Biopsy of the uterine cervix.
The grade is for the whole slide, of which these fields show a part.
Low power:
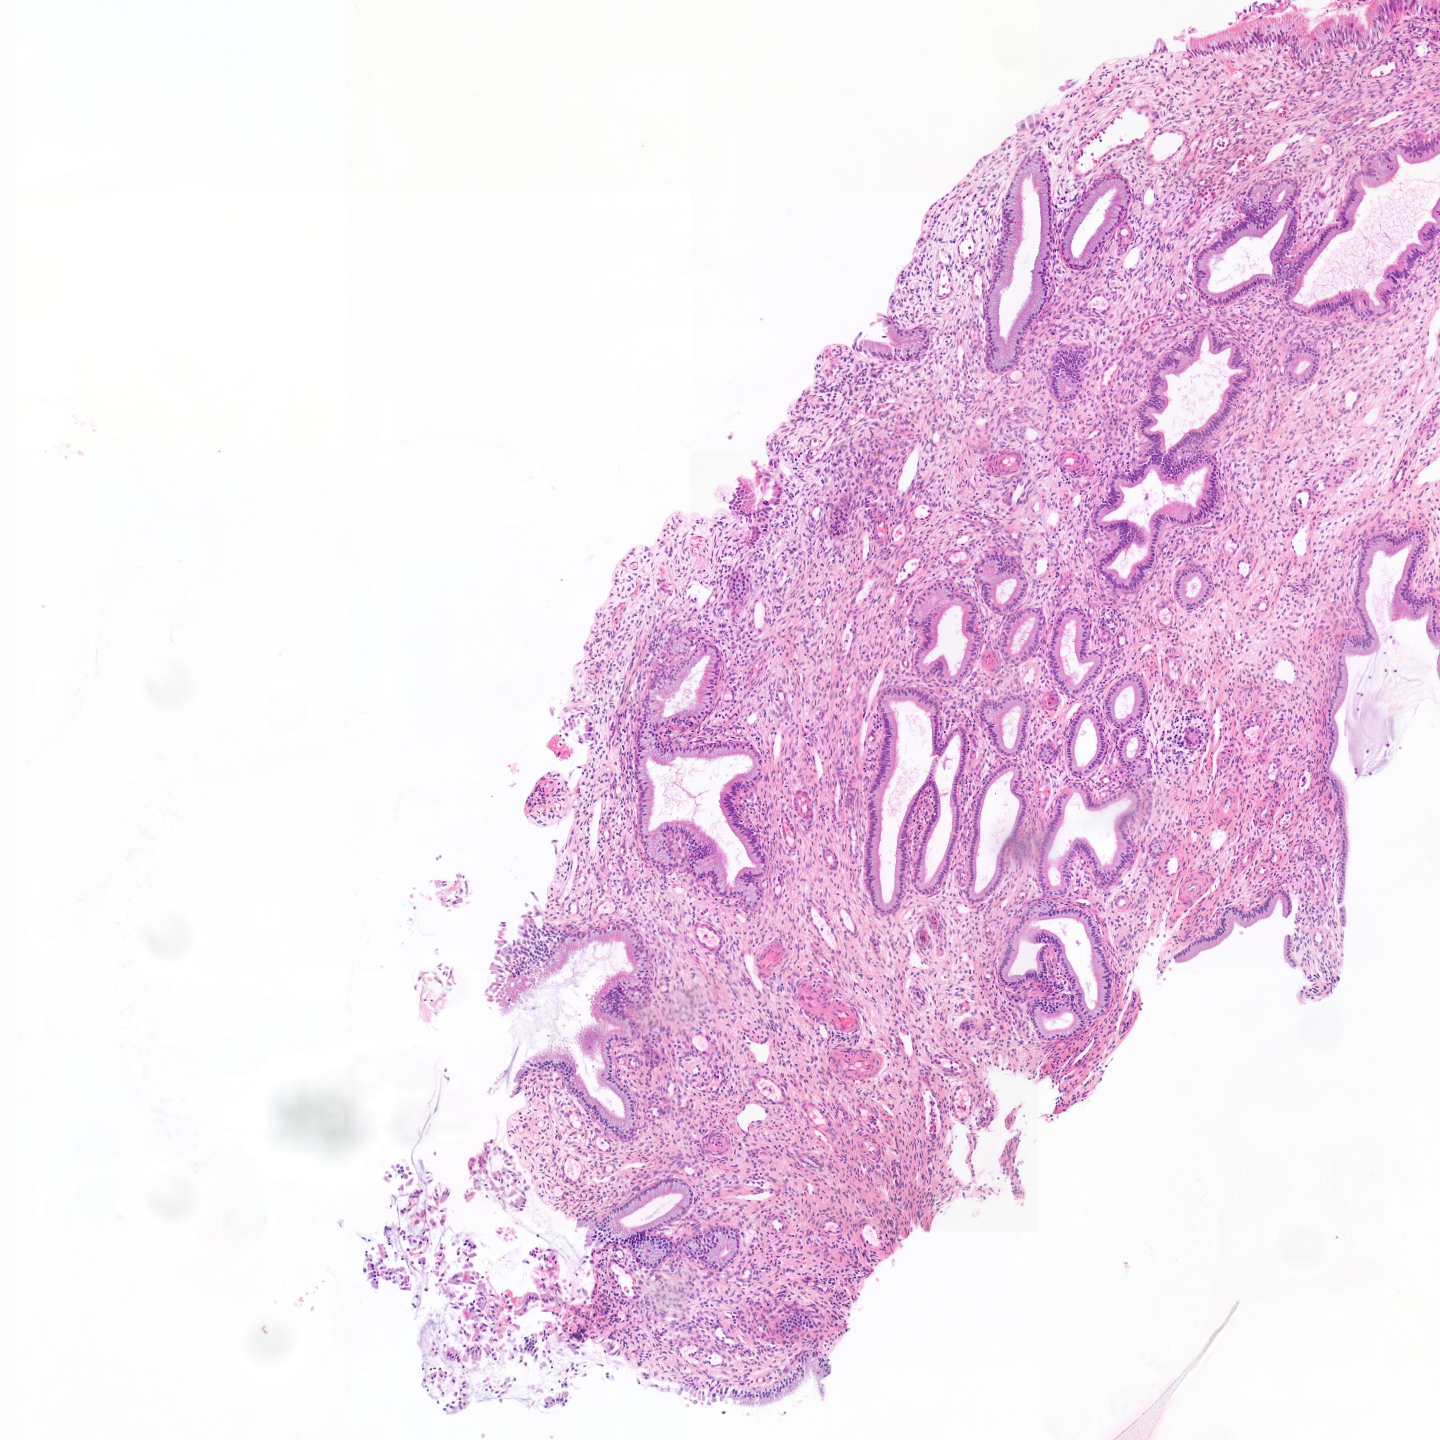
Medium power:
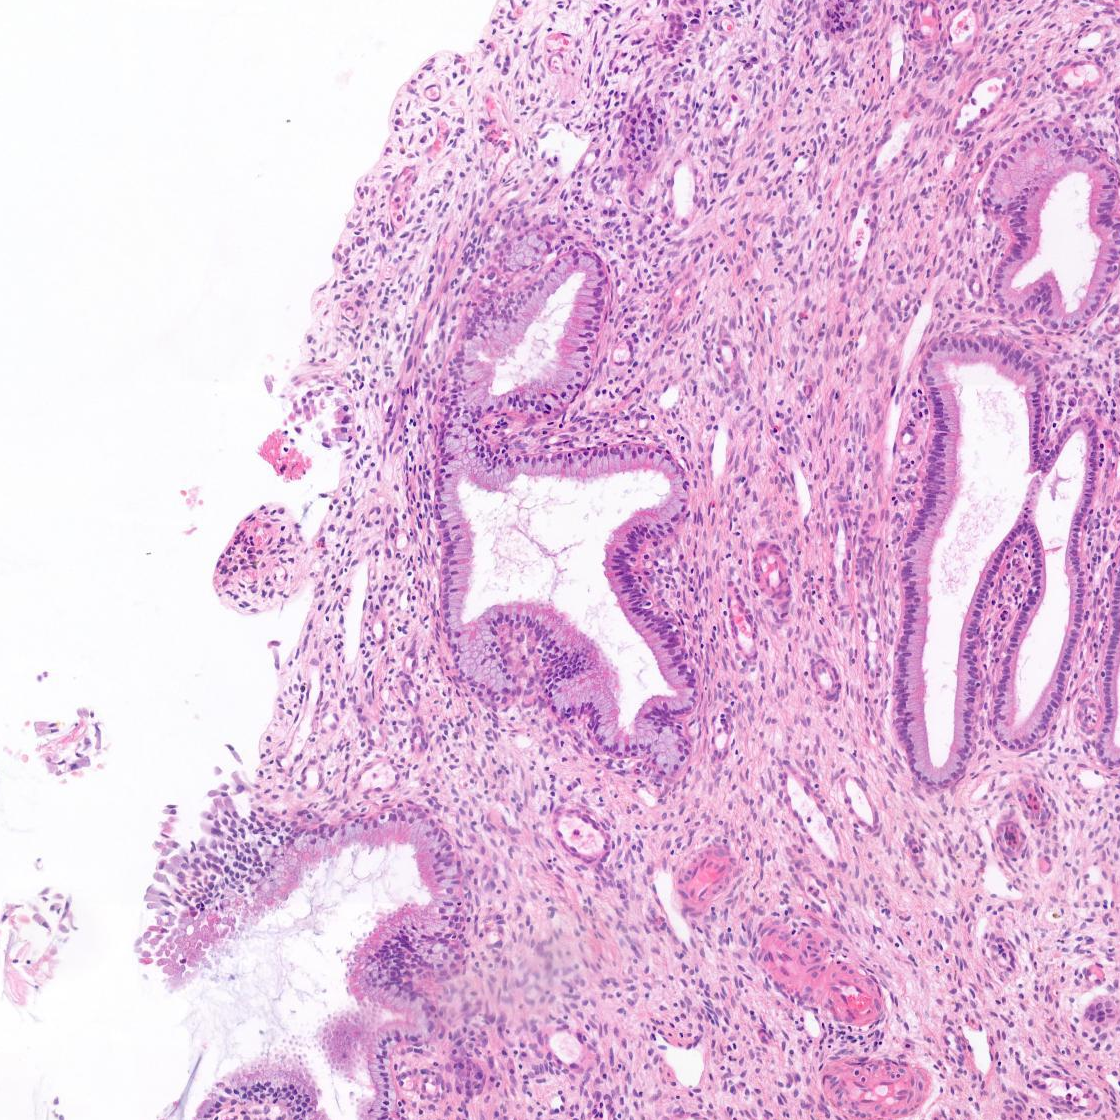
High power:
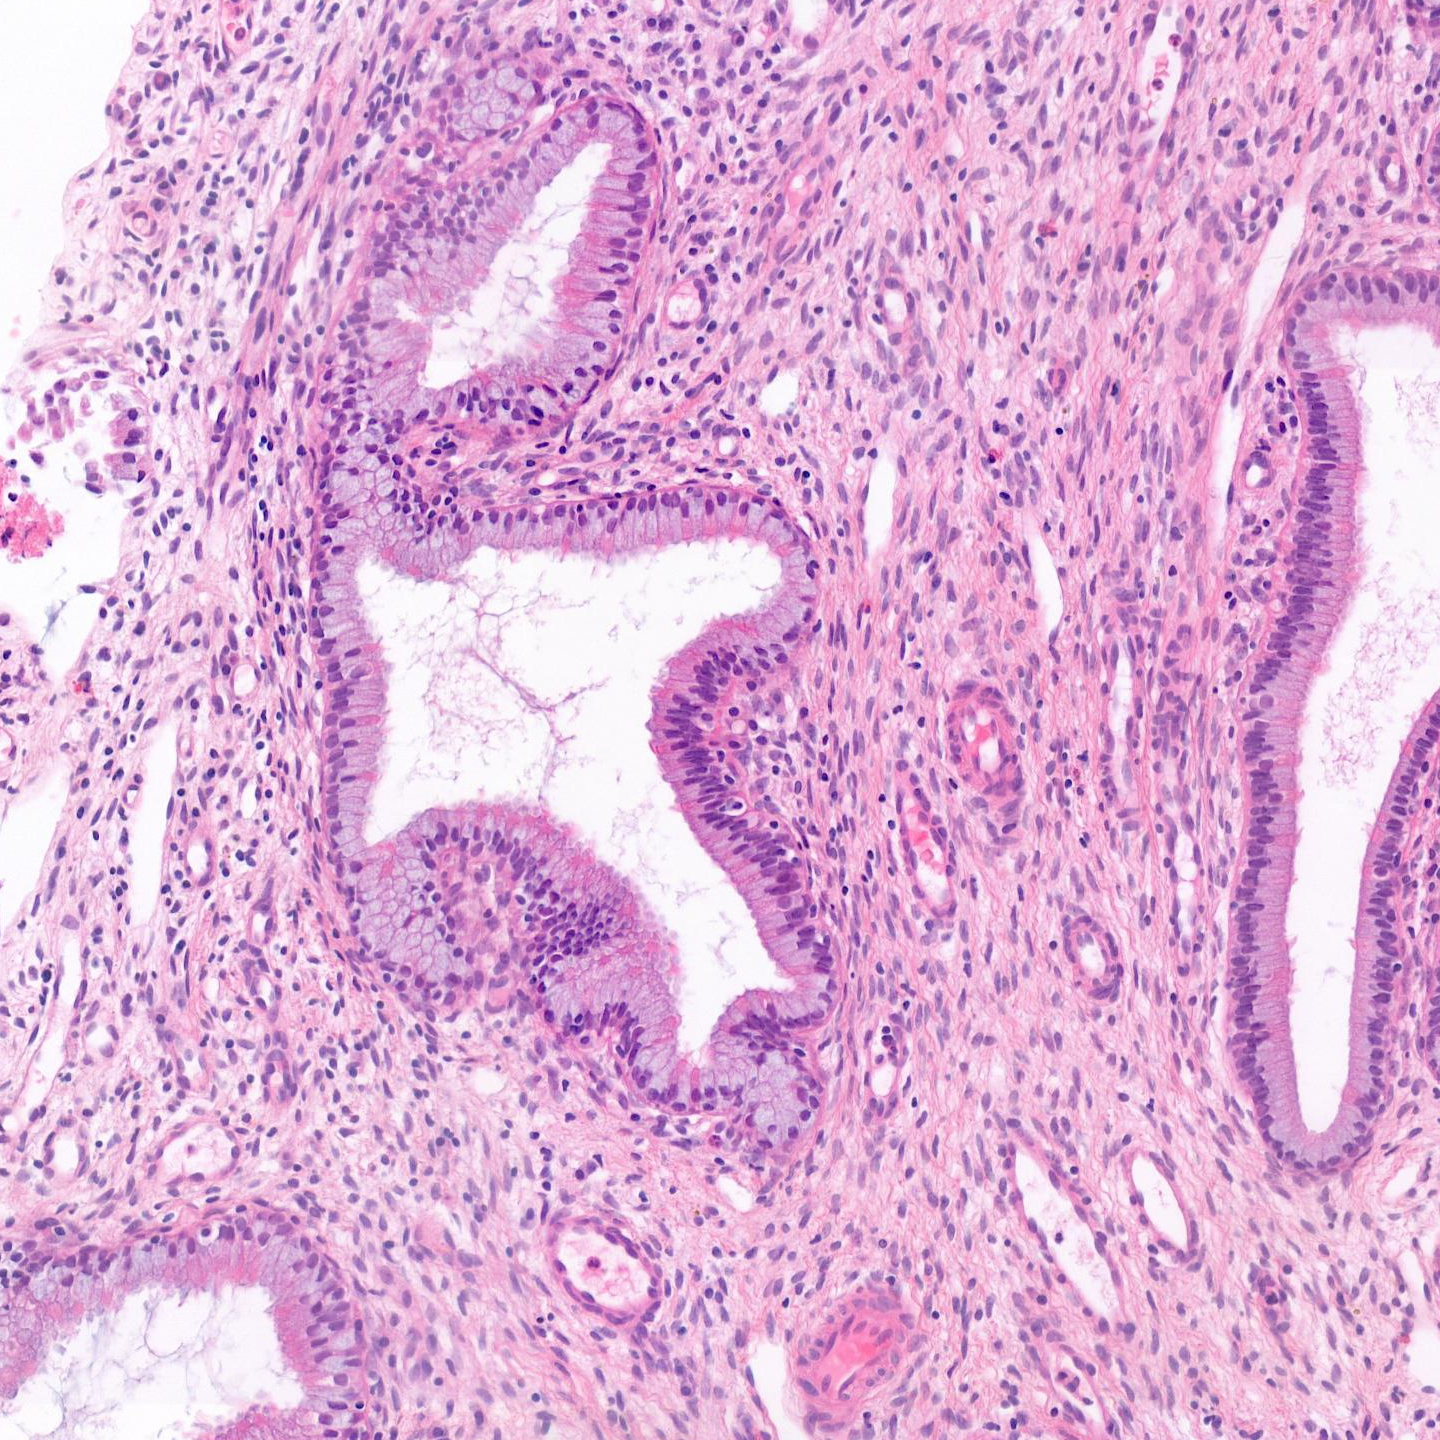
Most severe finding on the slide: benign (normal or subnormal).